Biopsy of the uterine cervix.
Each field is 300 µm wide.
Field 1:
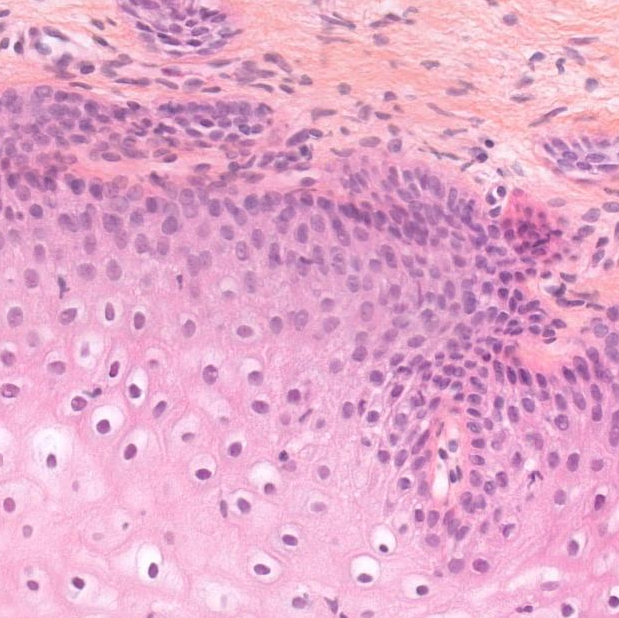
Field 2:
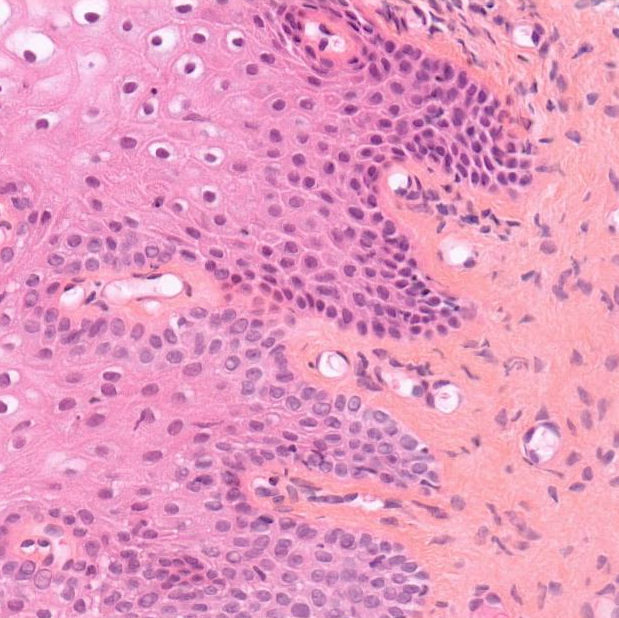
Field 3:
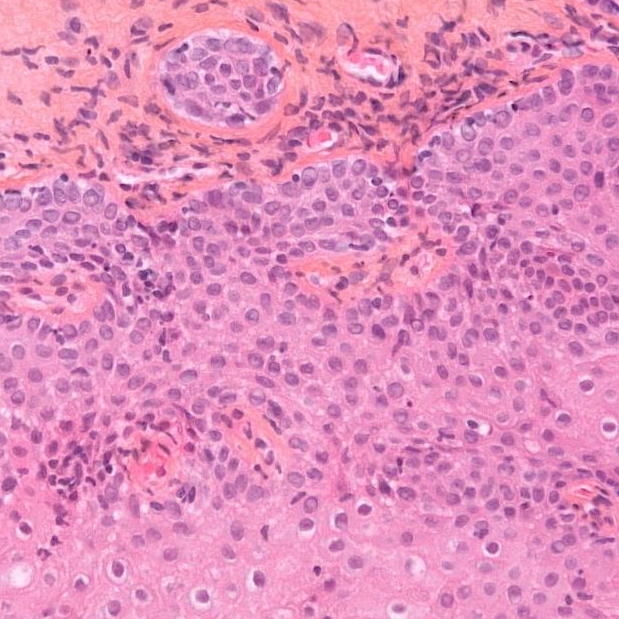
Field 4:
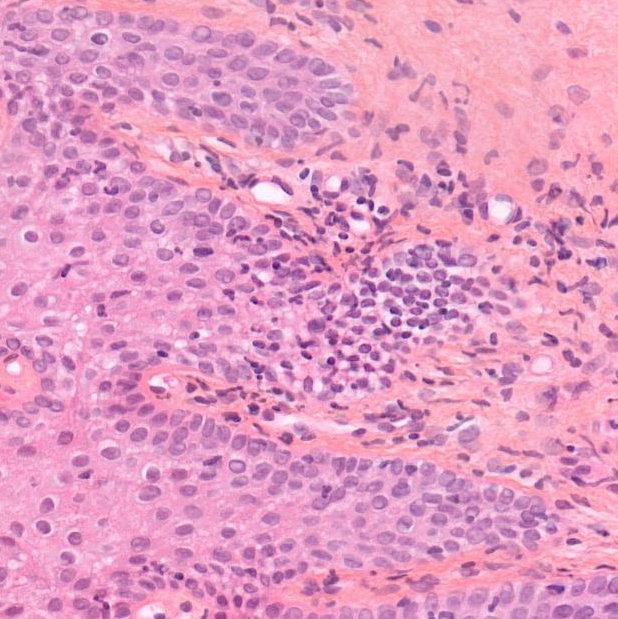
Field 1: benign (normal or subnormal).
Field 2: benign (normal or subnormal).
Field 3: benign (normal or subnormal).
Field 4: benign (normal or subnormal).